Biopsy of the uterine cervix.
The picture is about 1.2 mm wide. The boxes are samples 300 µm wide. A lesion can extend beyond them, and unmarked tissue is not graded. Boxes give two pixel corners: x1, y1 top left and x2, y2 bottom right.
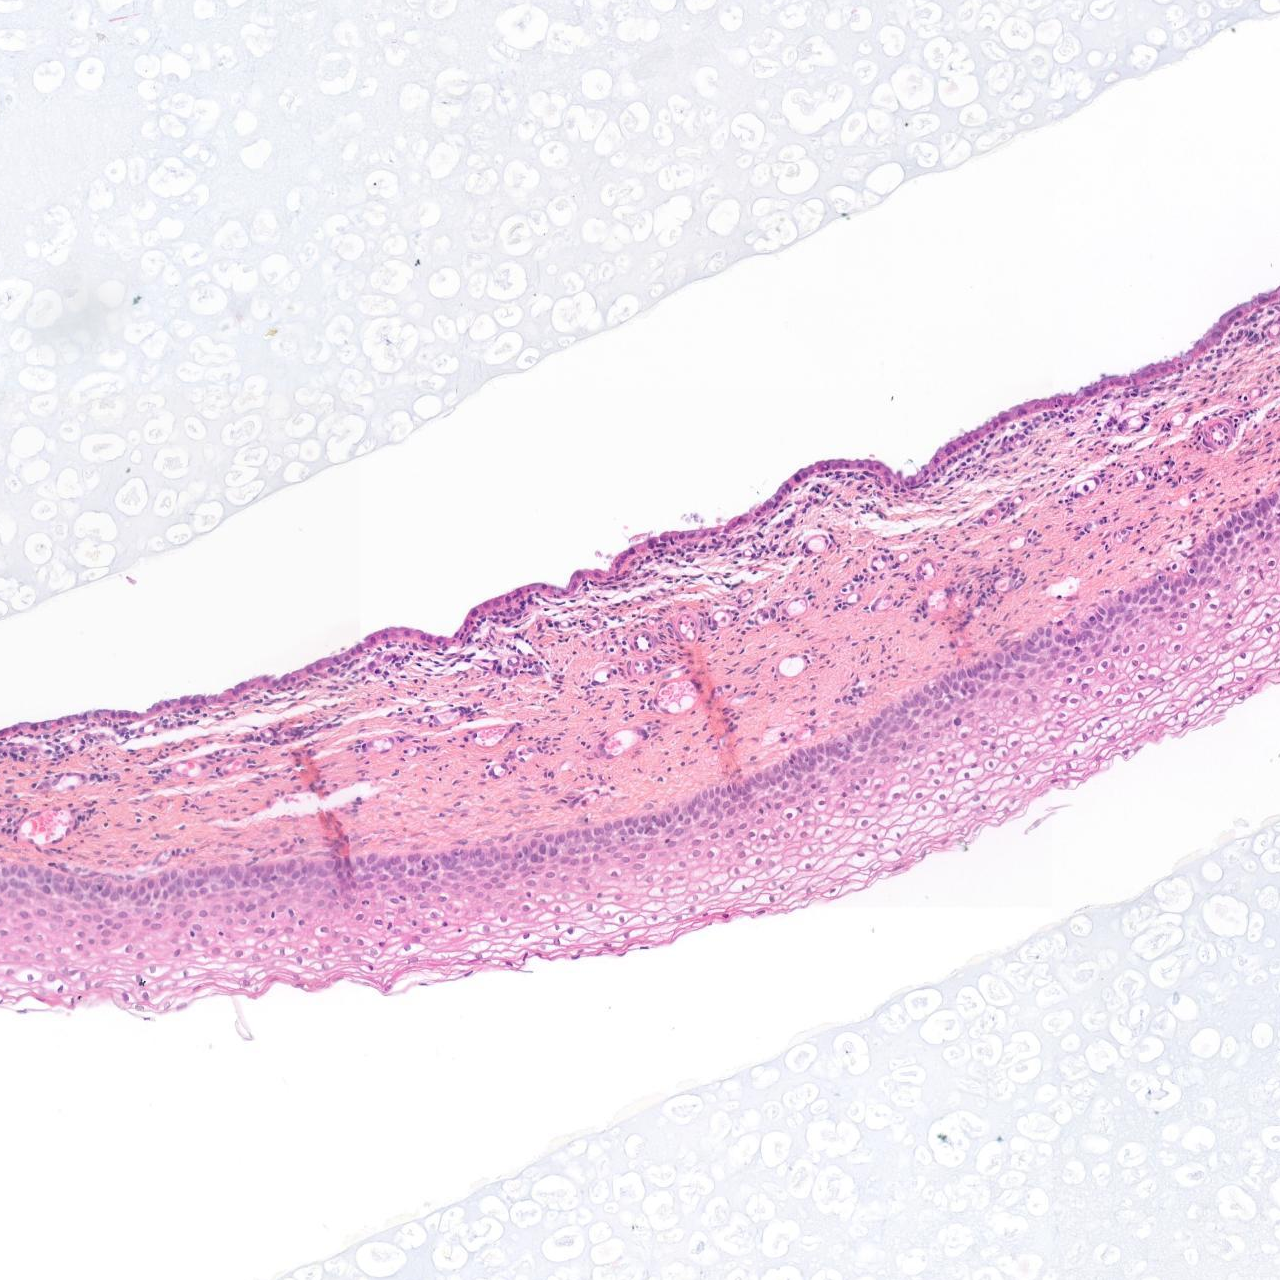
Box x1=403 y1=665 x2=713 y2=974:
Benign (normal or subnormal).
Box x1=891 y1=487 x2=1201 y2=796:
Benign (normal or subnormal).